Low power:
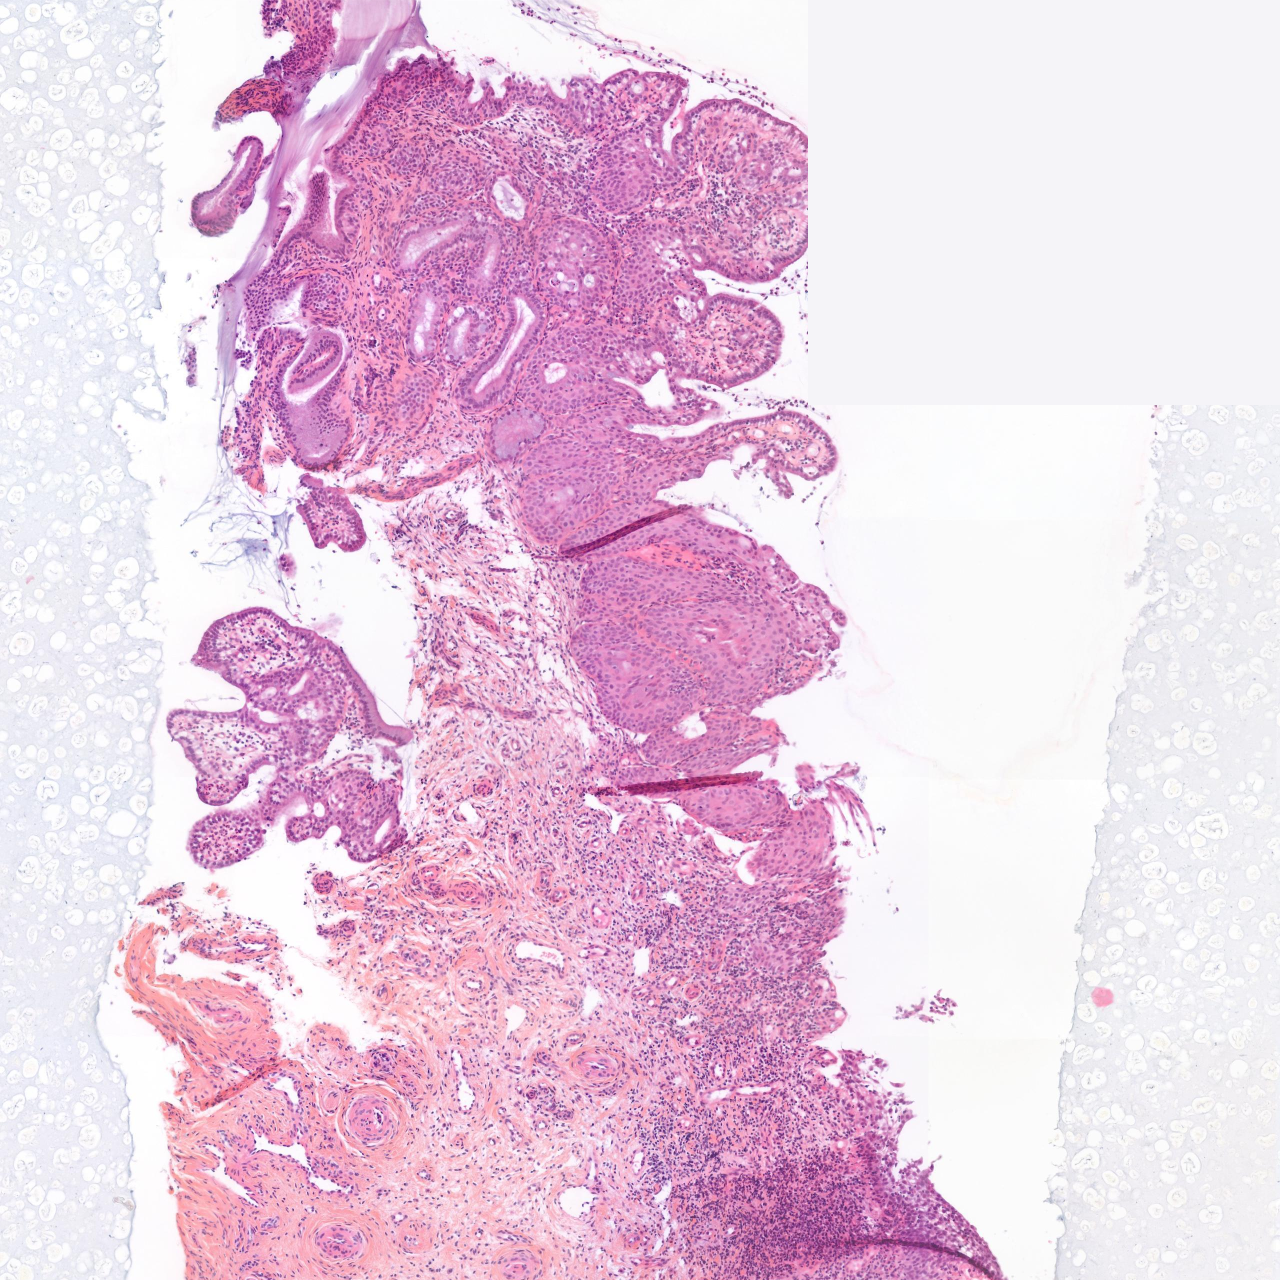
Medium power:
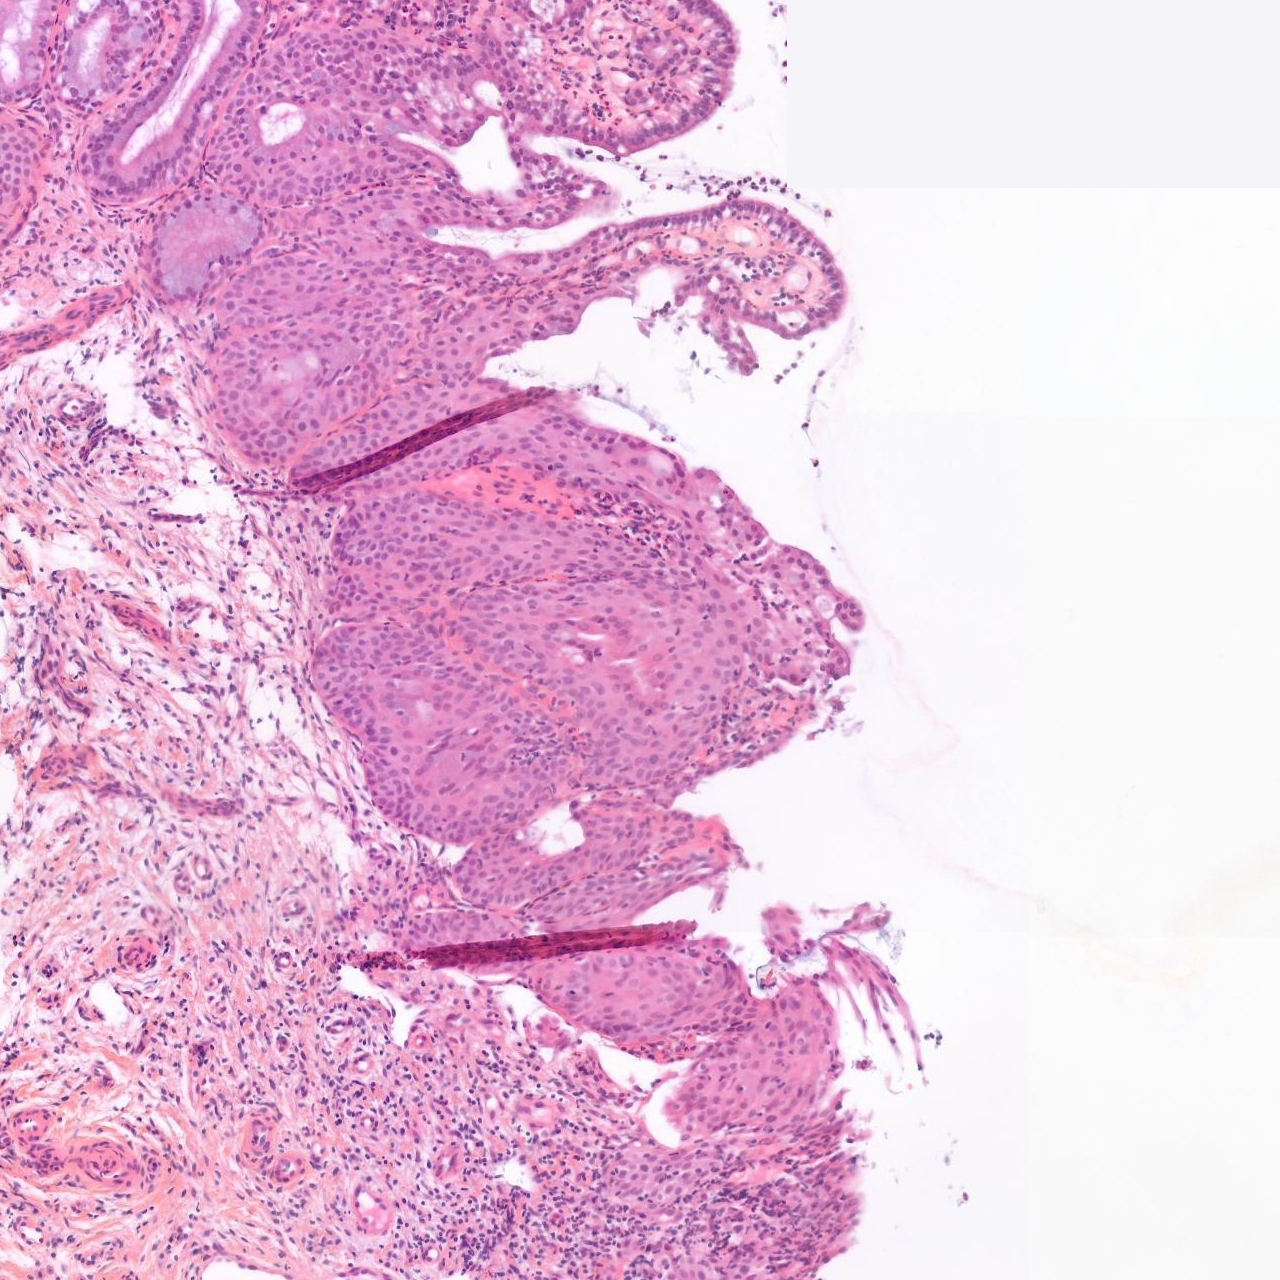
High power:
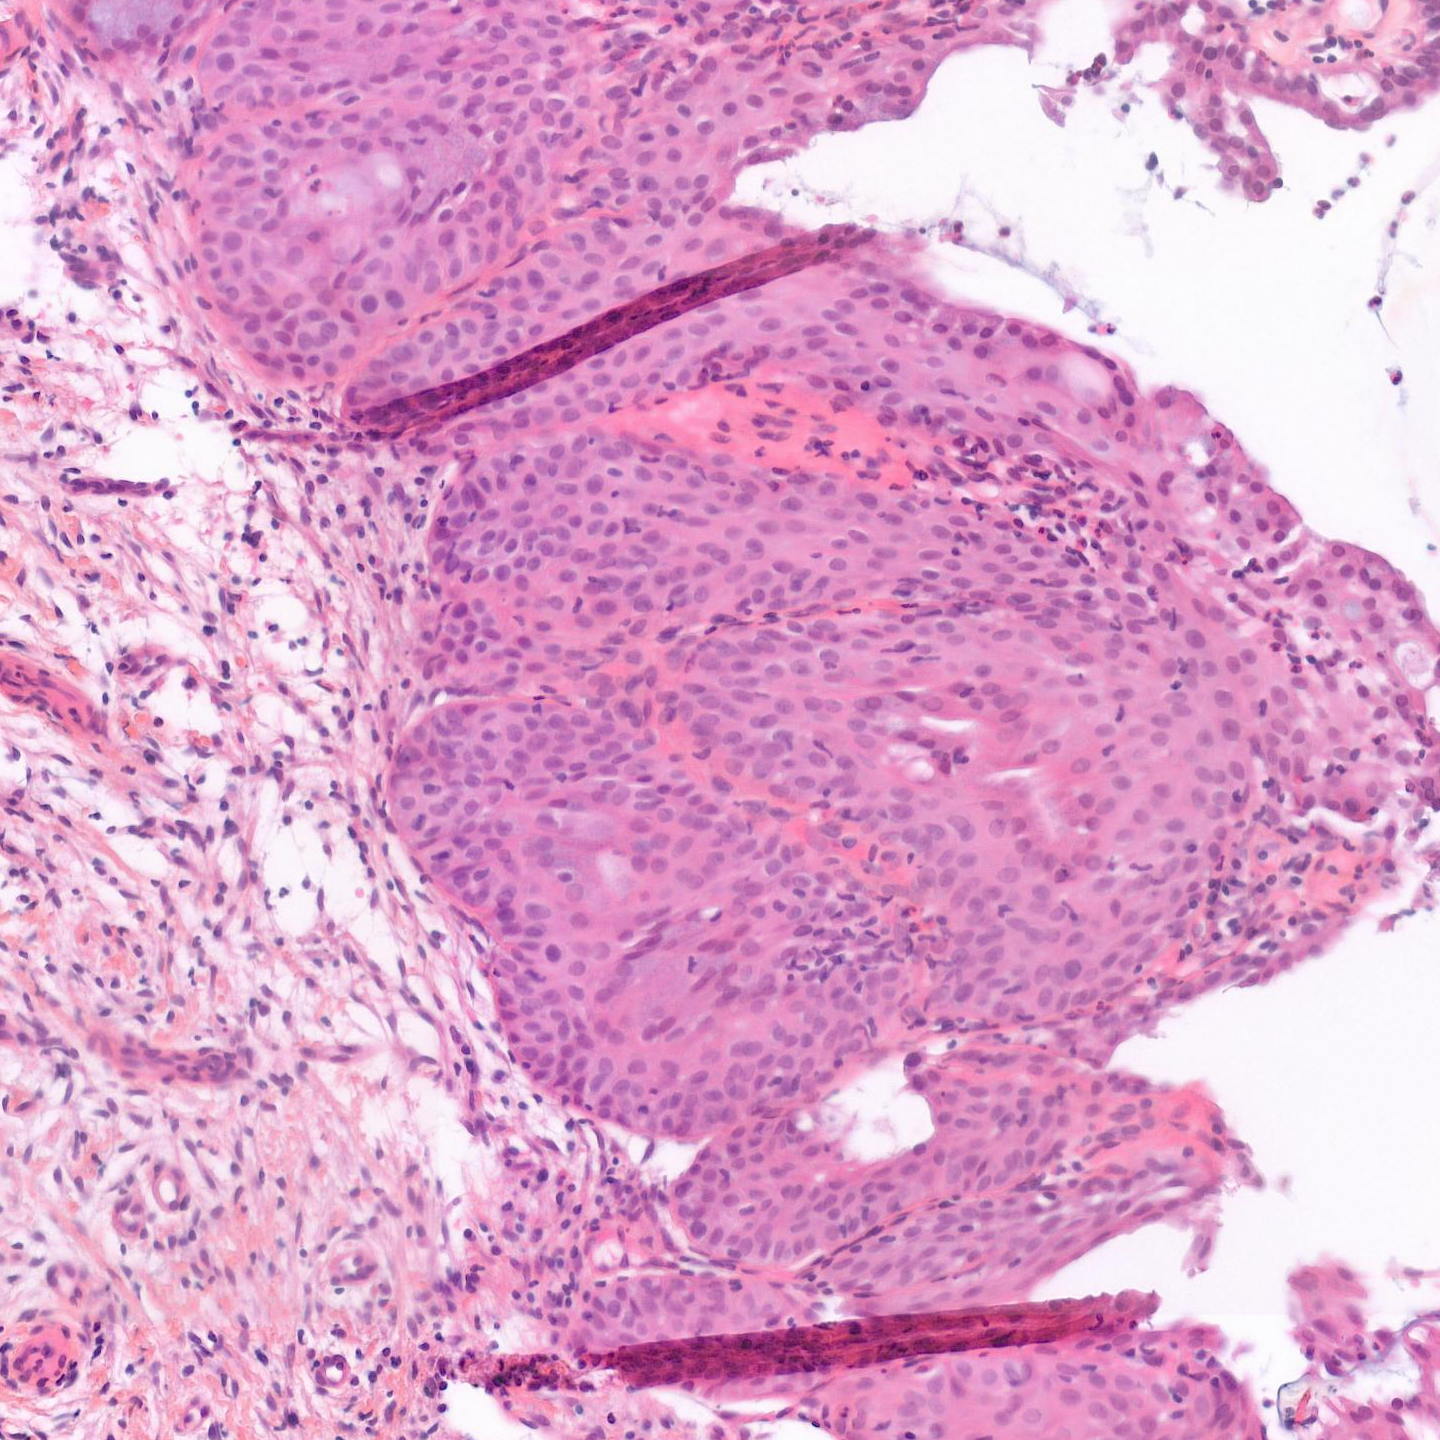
Biopsy of the uterine cervix.
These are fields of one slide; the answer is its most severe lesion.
Benign.